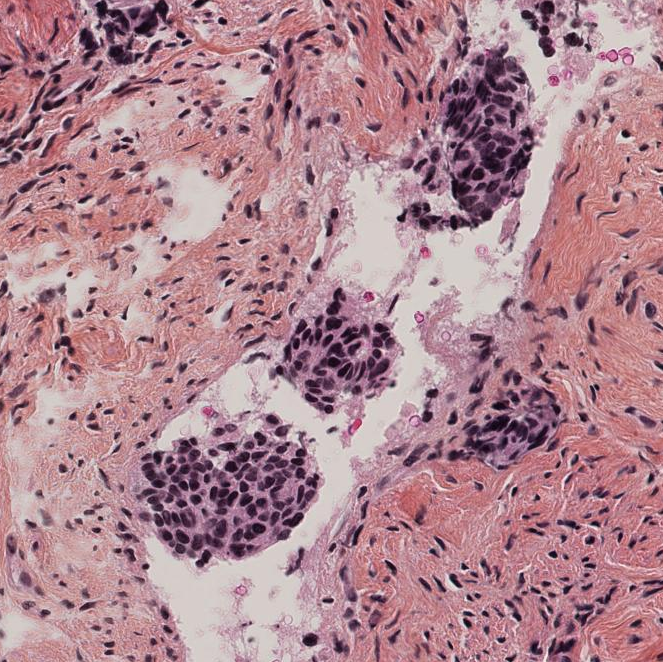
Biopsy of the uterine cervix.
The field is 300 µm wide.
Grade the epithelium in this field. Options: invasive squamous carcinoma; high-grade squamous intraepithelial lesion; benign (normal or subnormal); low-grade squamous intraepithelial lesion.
Invasive squamous carcinoma.